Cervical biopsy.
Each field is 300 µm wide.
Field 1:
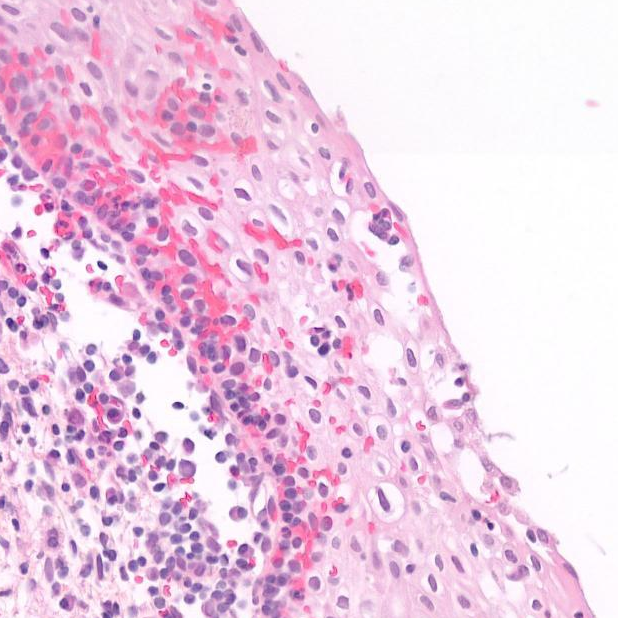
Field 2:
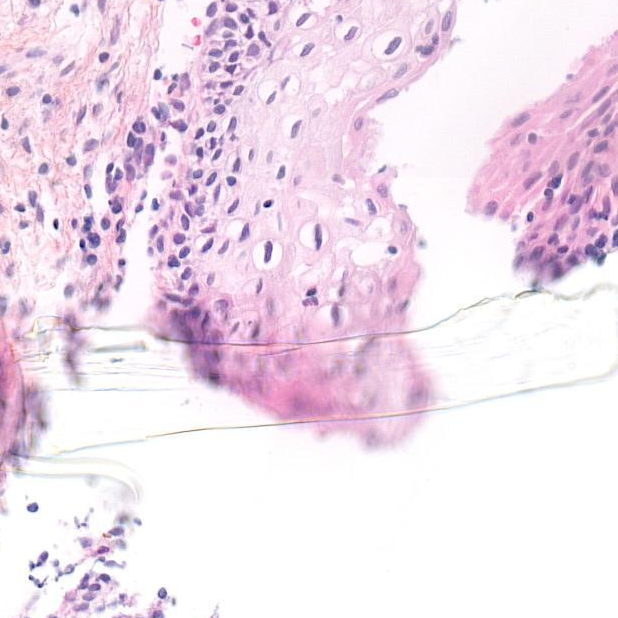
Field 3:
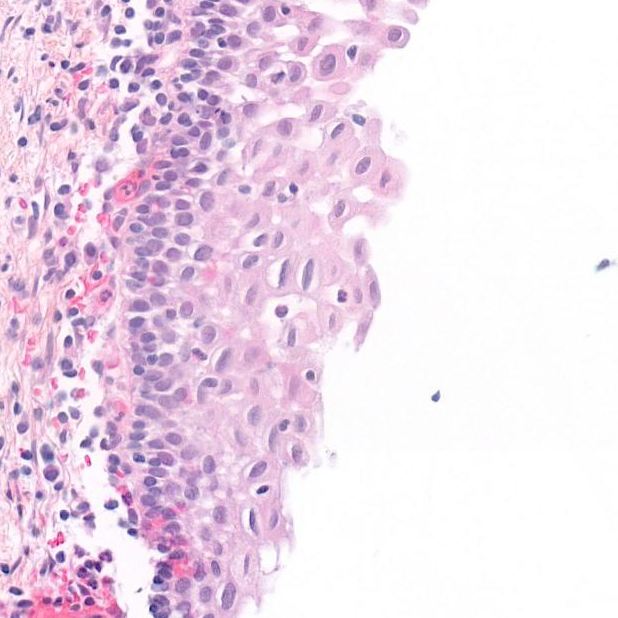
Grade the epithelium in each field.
Field 1: LSIL (low-grade squamous intraepithelial lesion).
Field 2: LSIL (low-grade squamous intraepithelial lesion).
Field 3: LSIL (low-grade squamous intraepithelial lesion).